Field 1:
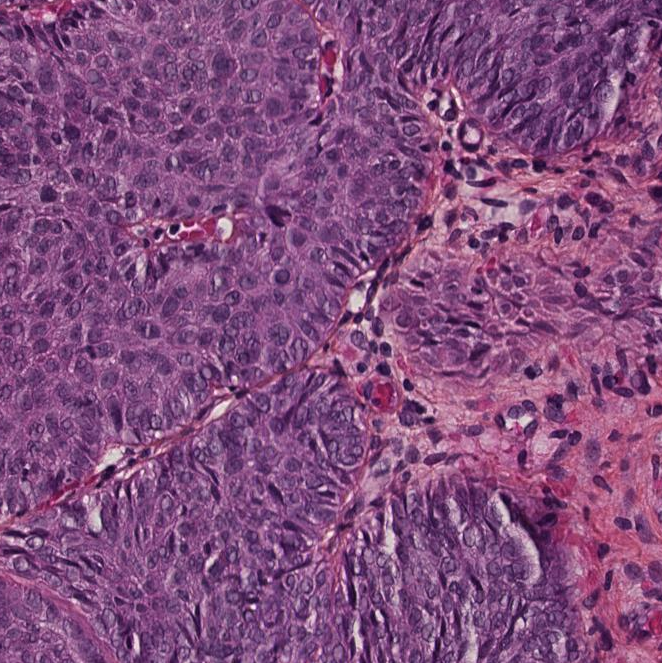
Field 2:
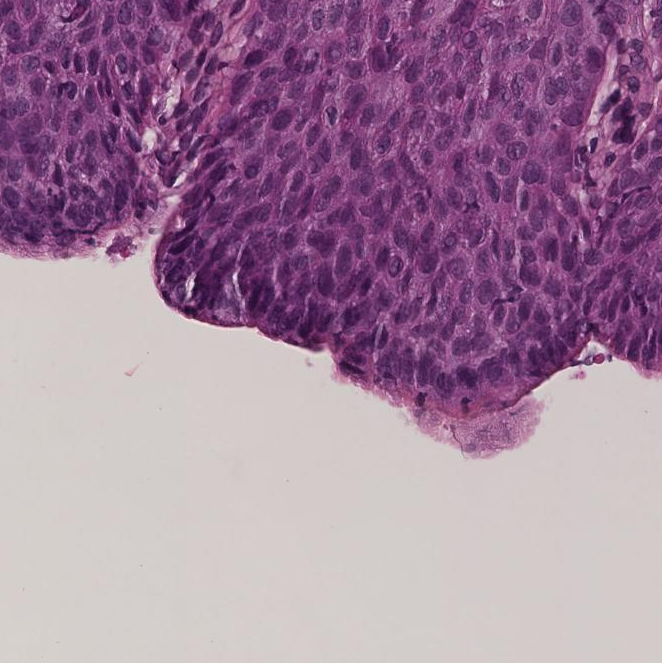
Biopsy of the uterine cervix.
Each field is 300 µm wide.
Field 1: HSIL (high-grade squamous intraepithelial lesion).
Field 2: HSIL (high-grade squamous intraepithelial lesion).